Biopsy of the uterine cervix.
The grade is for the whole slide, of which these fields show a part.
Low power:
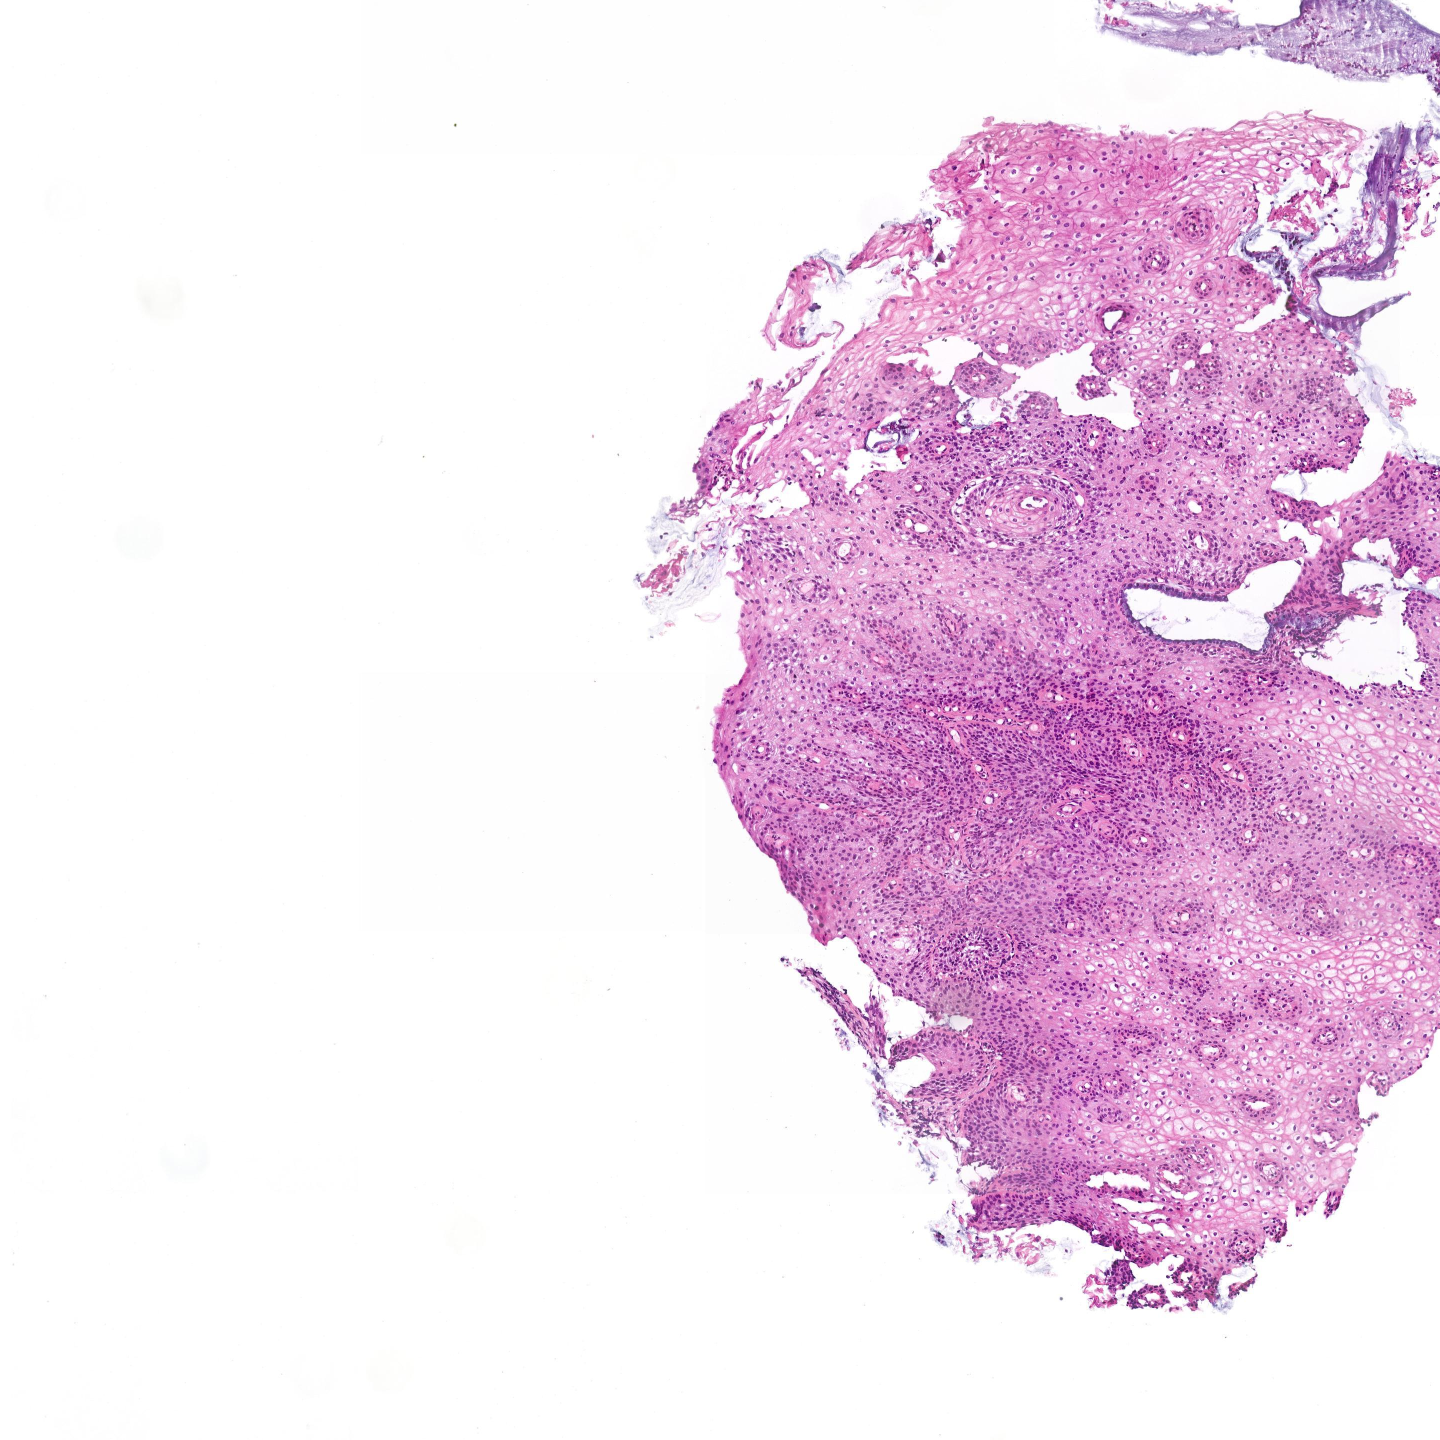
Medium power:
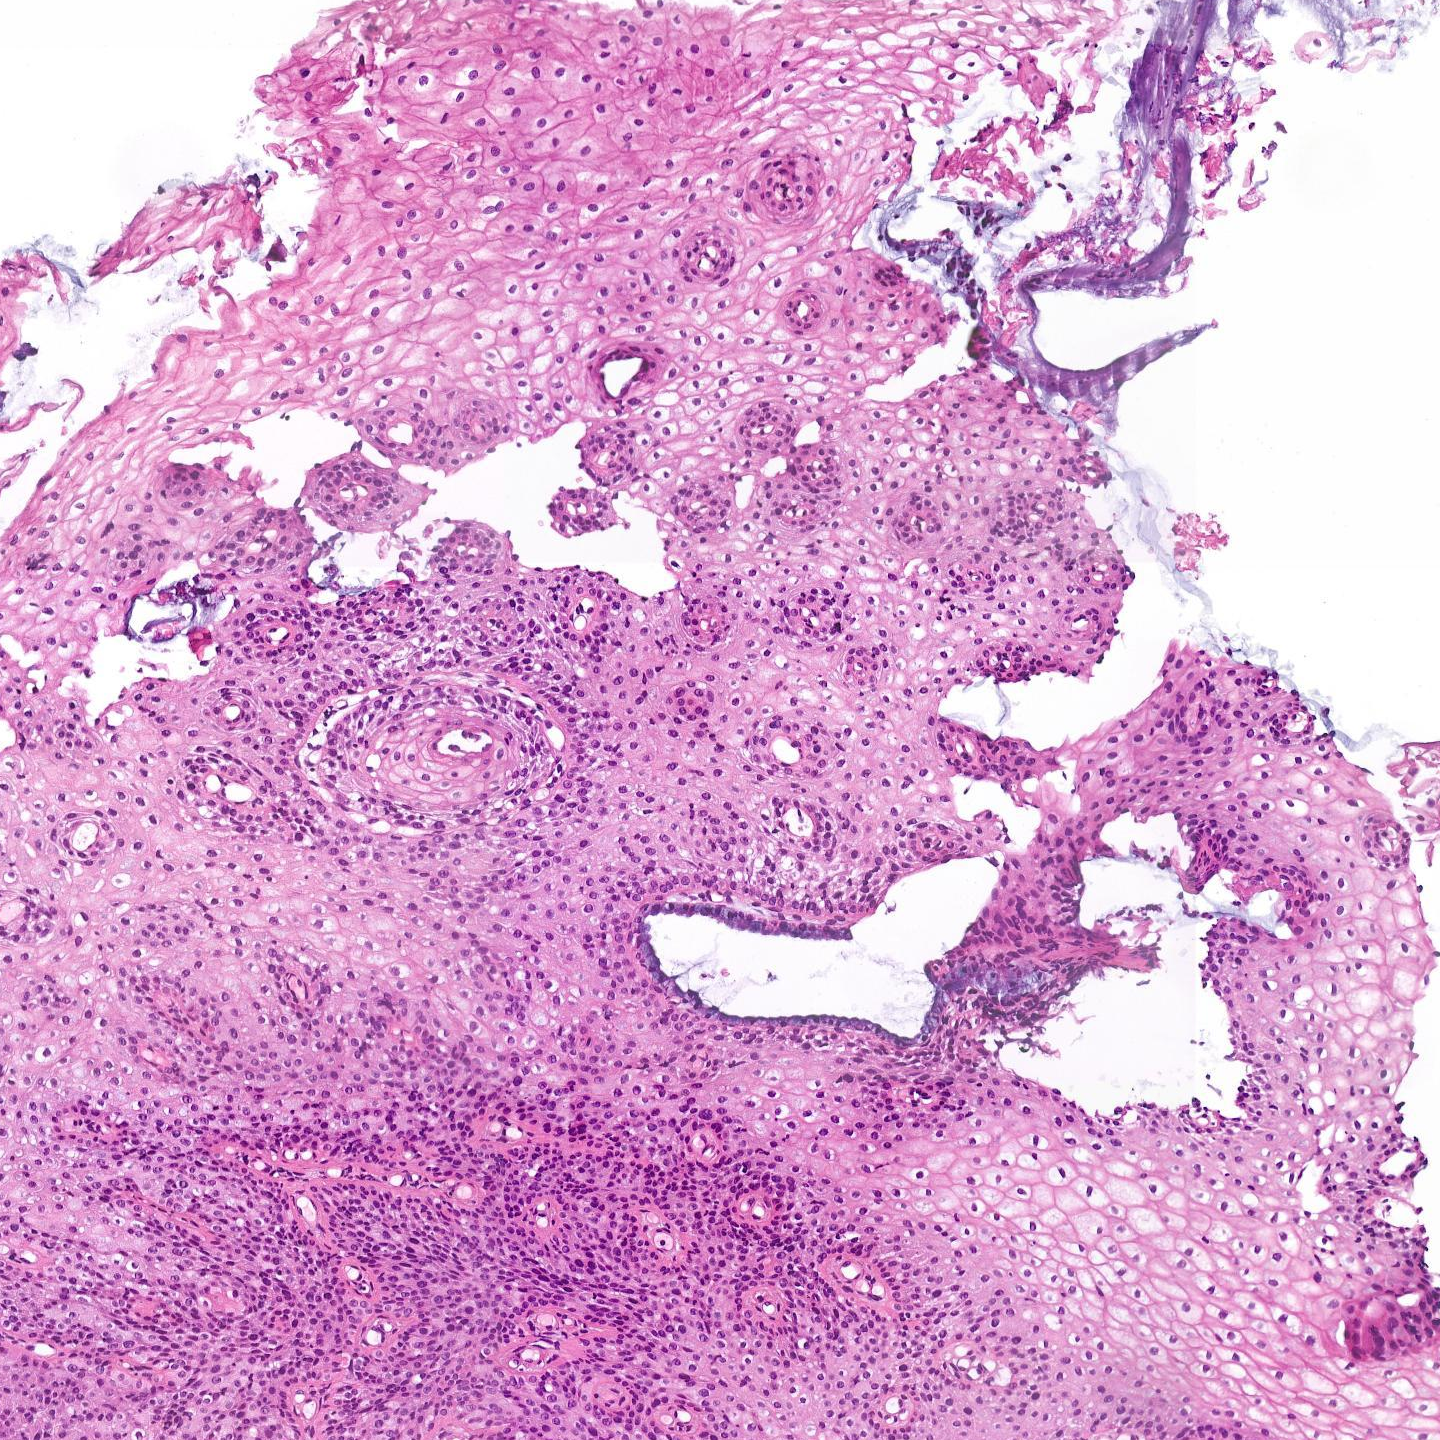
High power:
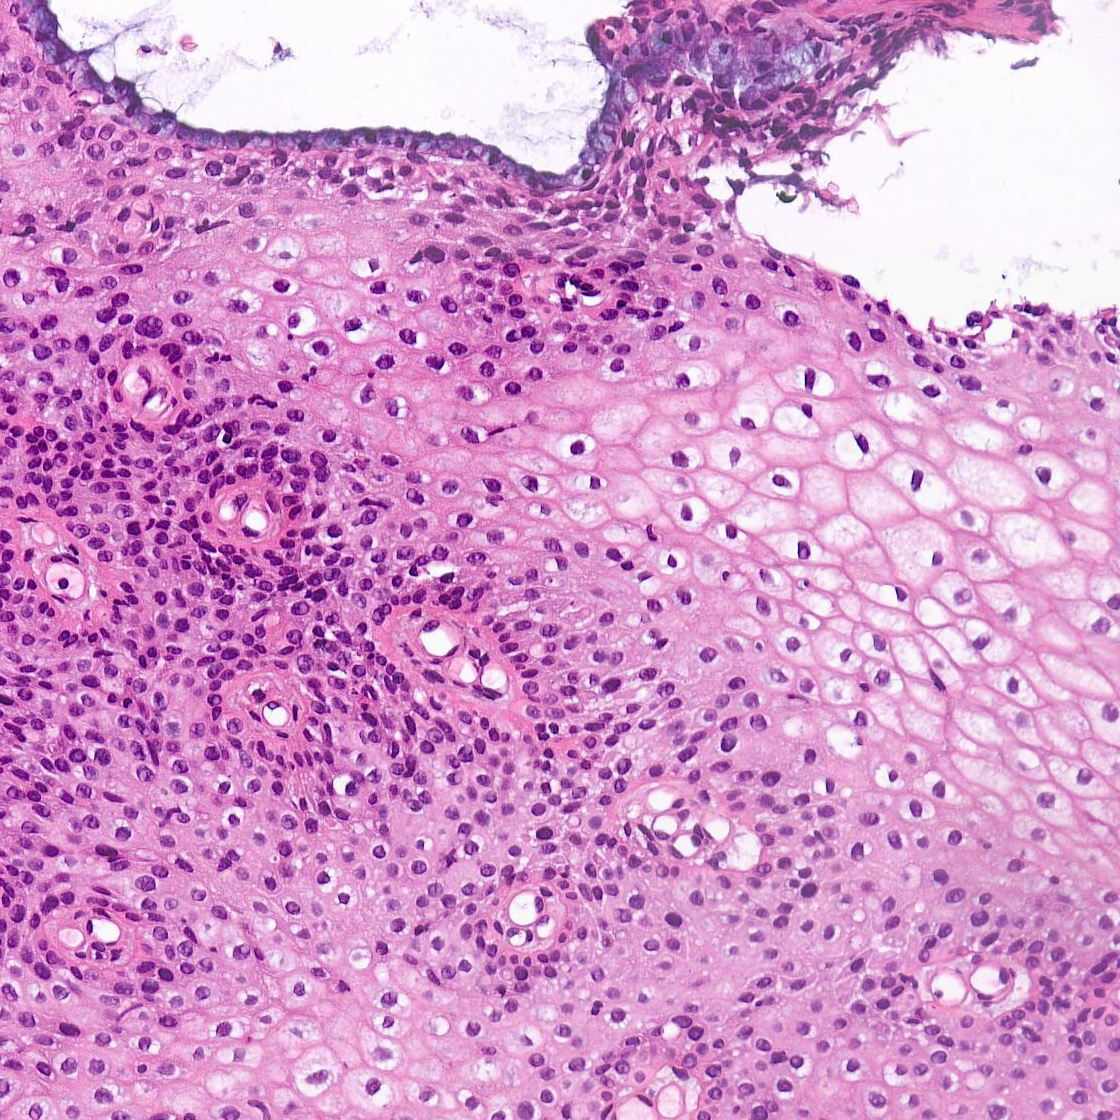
Benign.